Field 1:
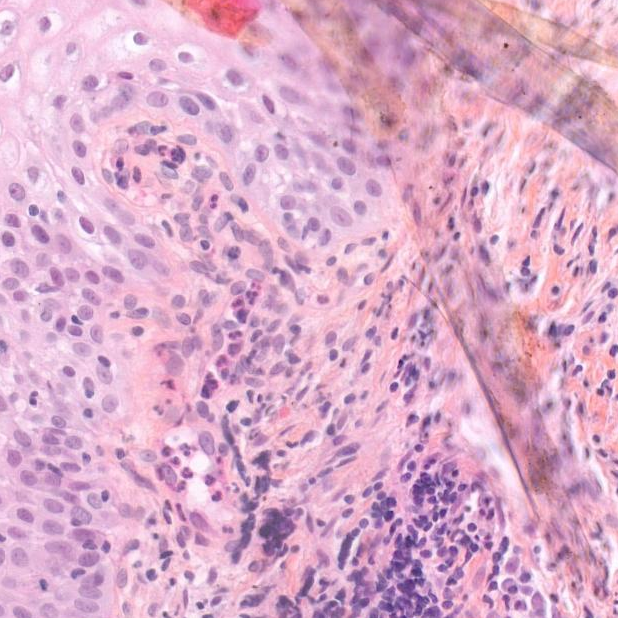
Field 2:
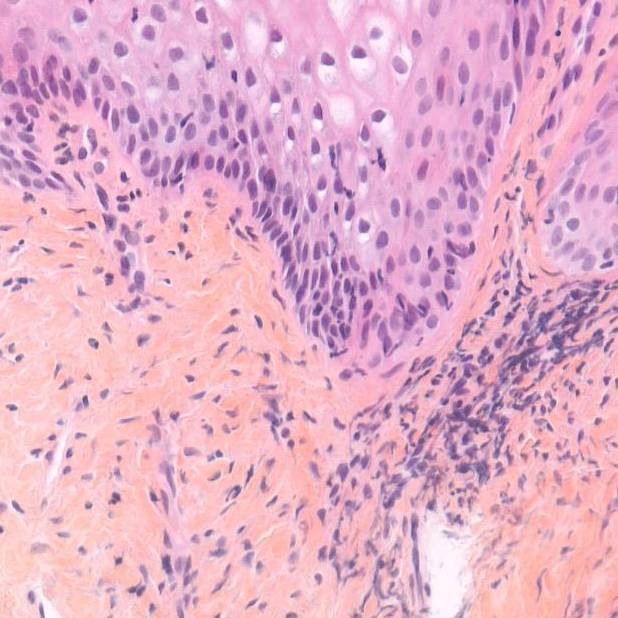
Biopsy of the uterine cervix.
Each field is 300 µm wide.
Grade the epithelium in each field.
Field 1: benign (normal or subnormal).
Field 2: benign (normal or subnormal).